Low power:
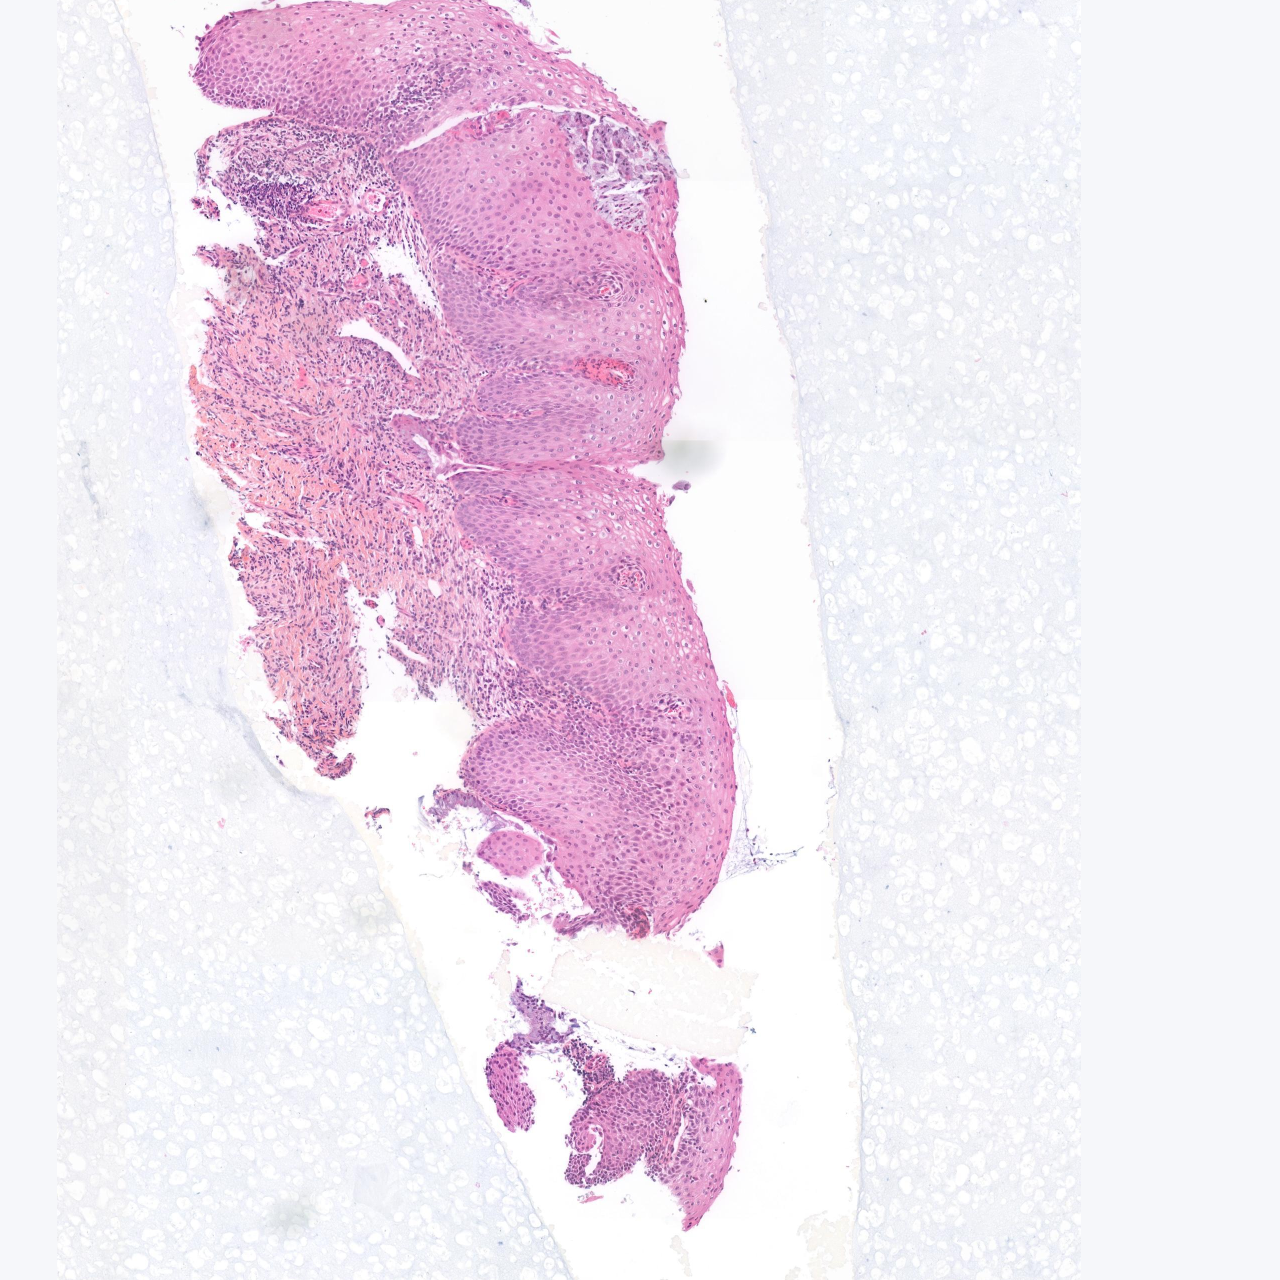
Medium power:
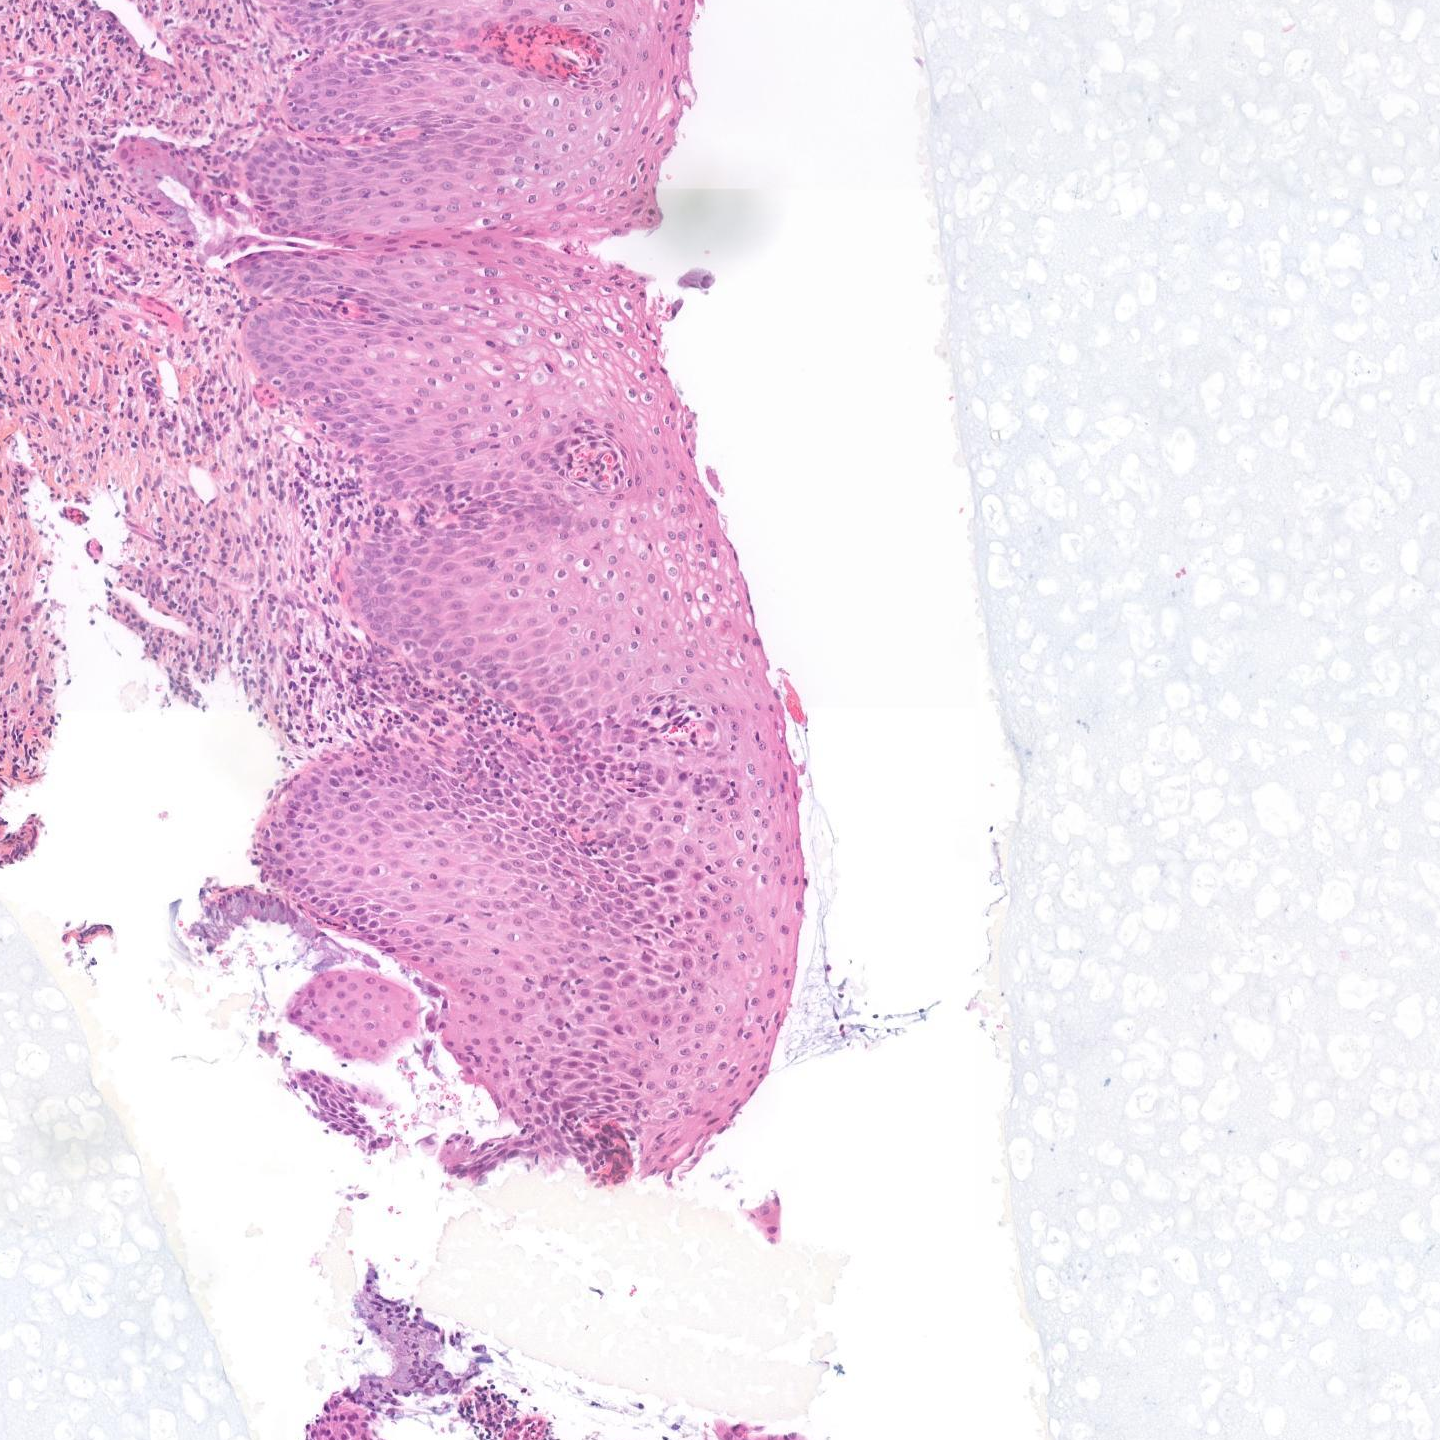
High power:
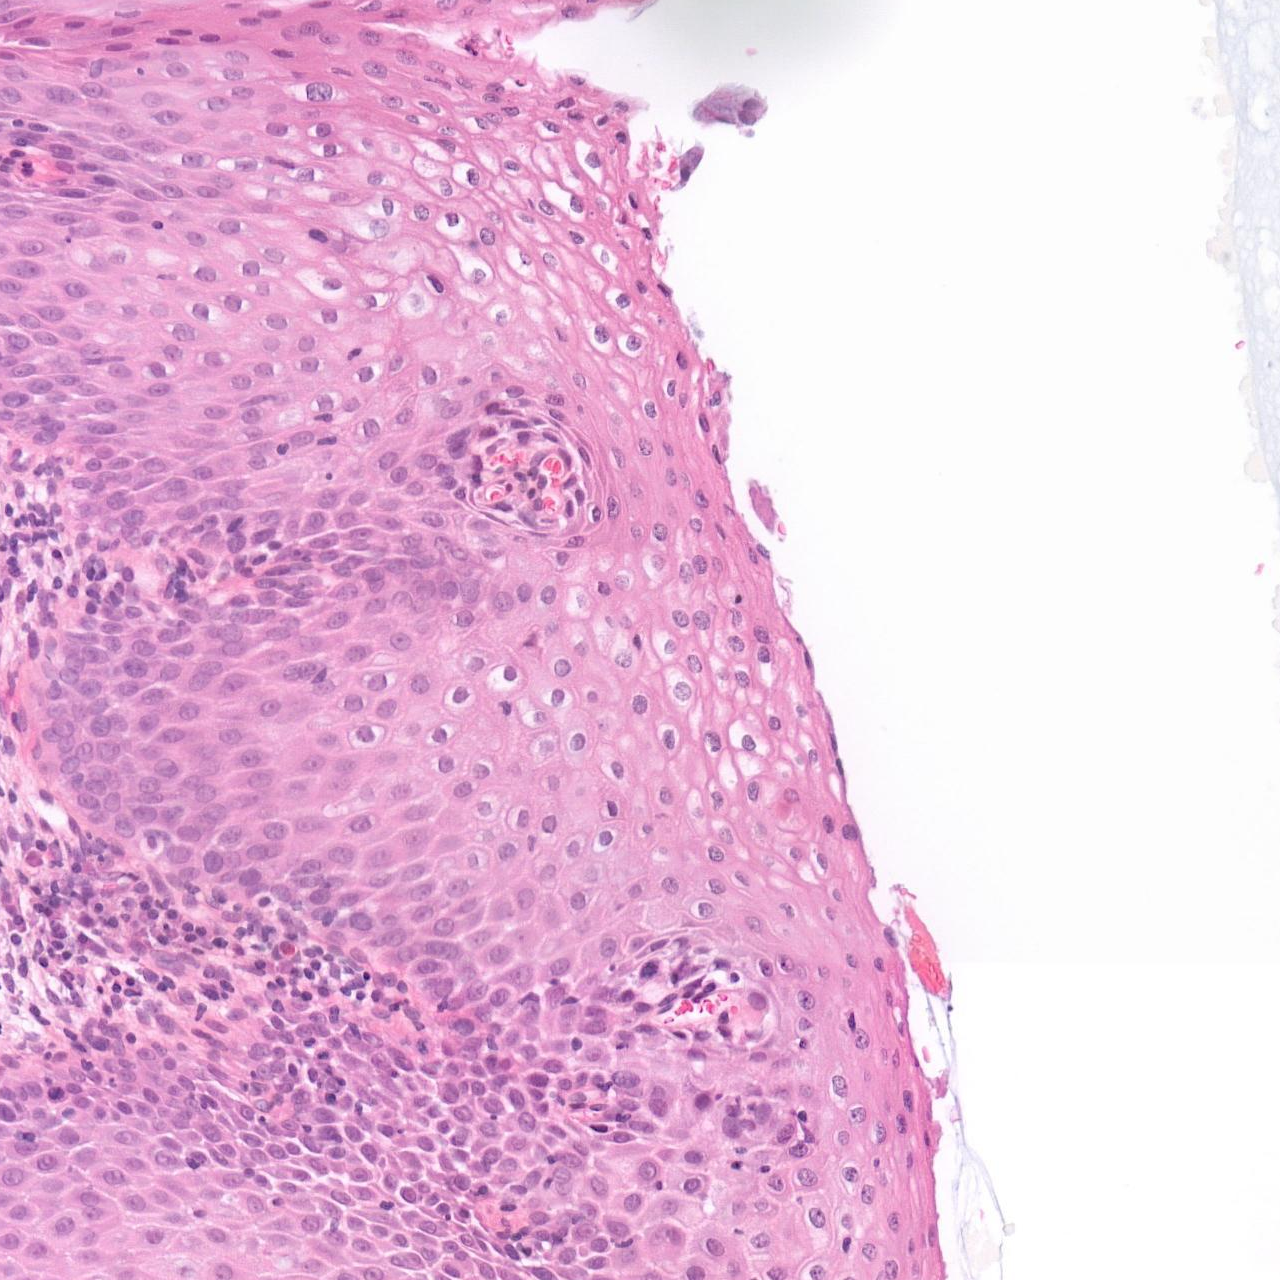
Cervical biopsy.
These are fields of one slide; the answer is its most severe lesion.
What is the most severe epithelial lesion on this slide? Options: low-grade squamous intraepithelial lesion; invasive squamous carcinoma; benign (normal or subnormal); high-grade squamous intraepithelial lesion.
Low-grade squamous intraepithelial lesion.